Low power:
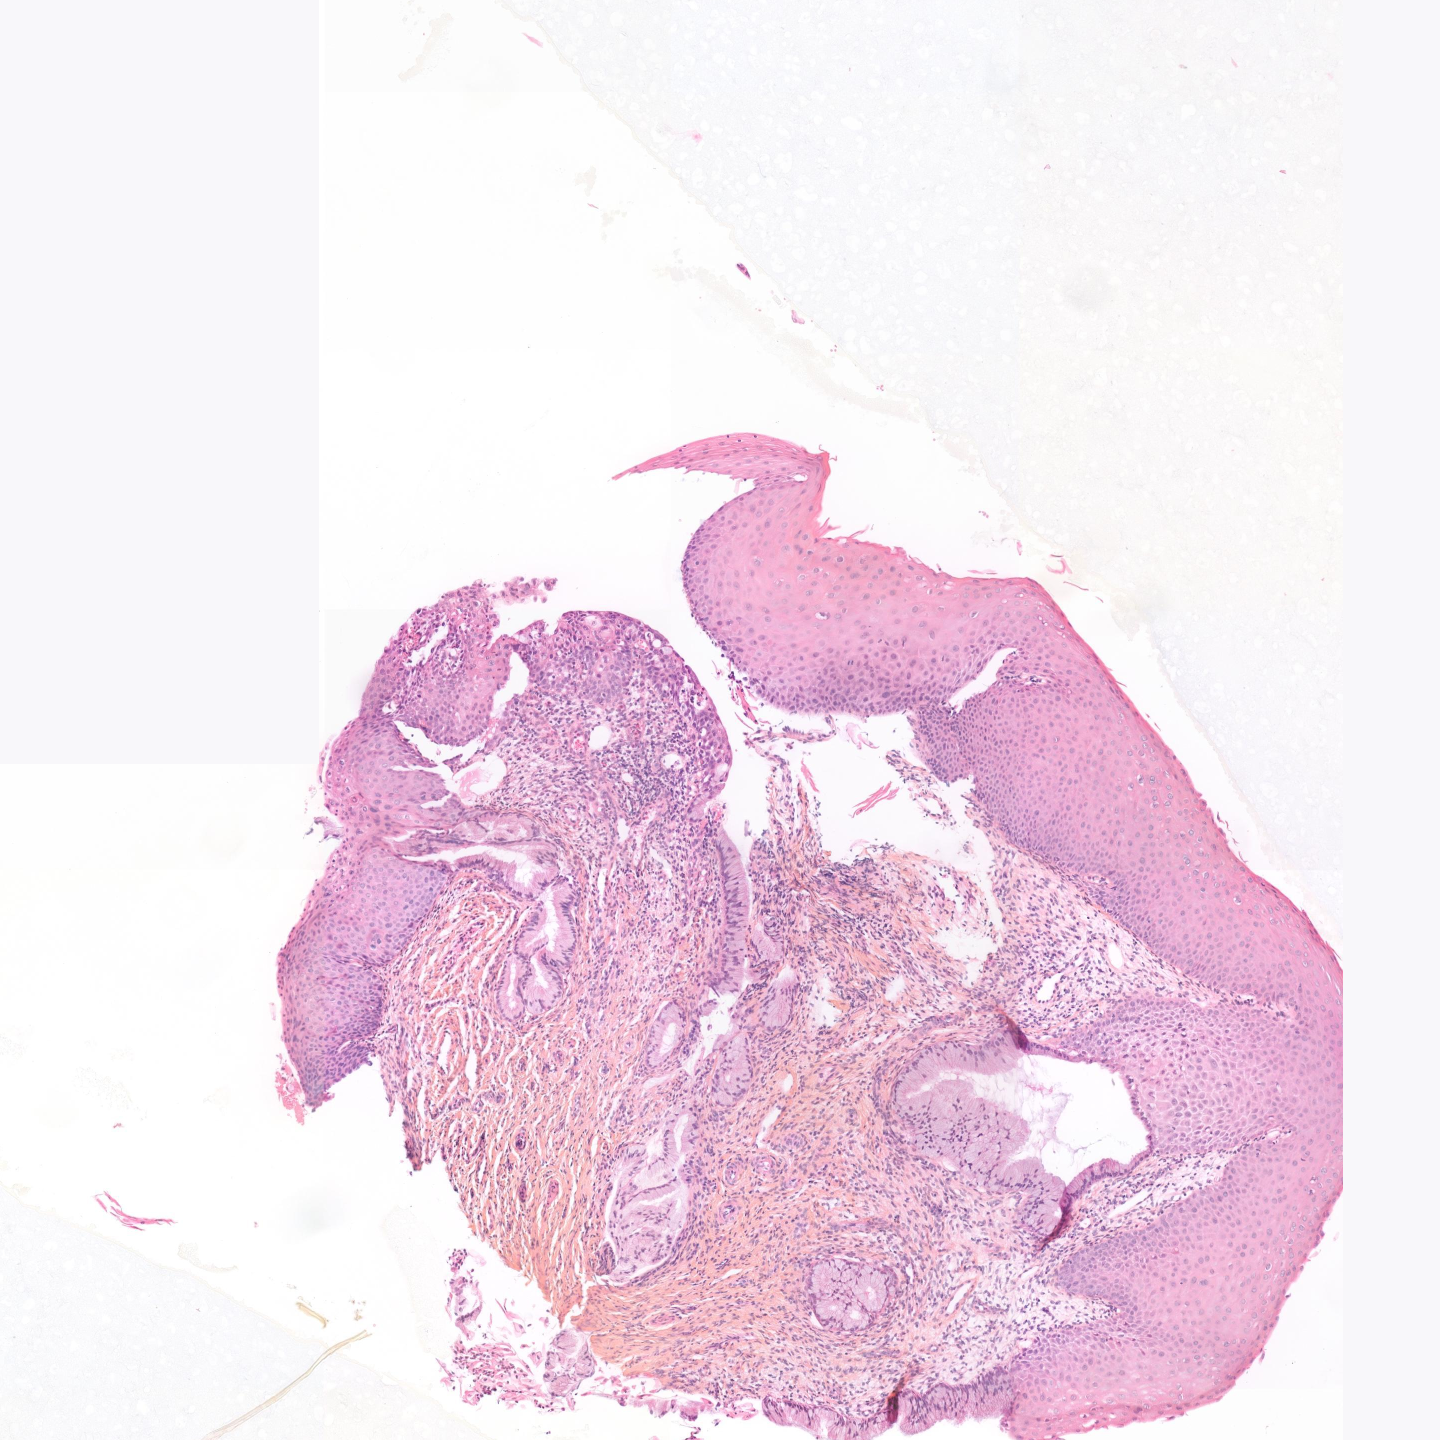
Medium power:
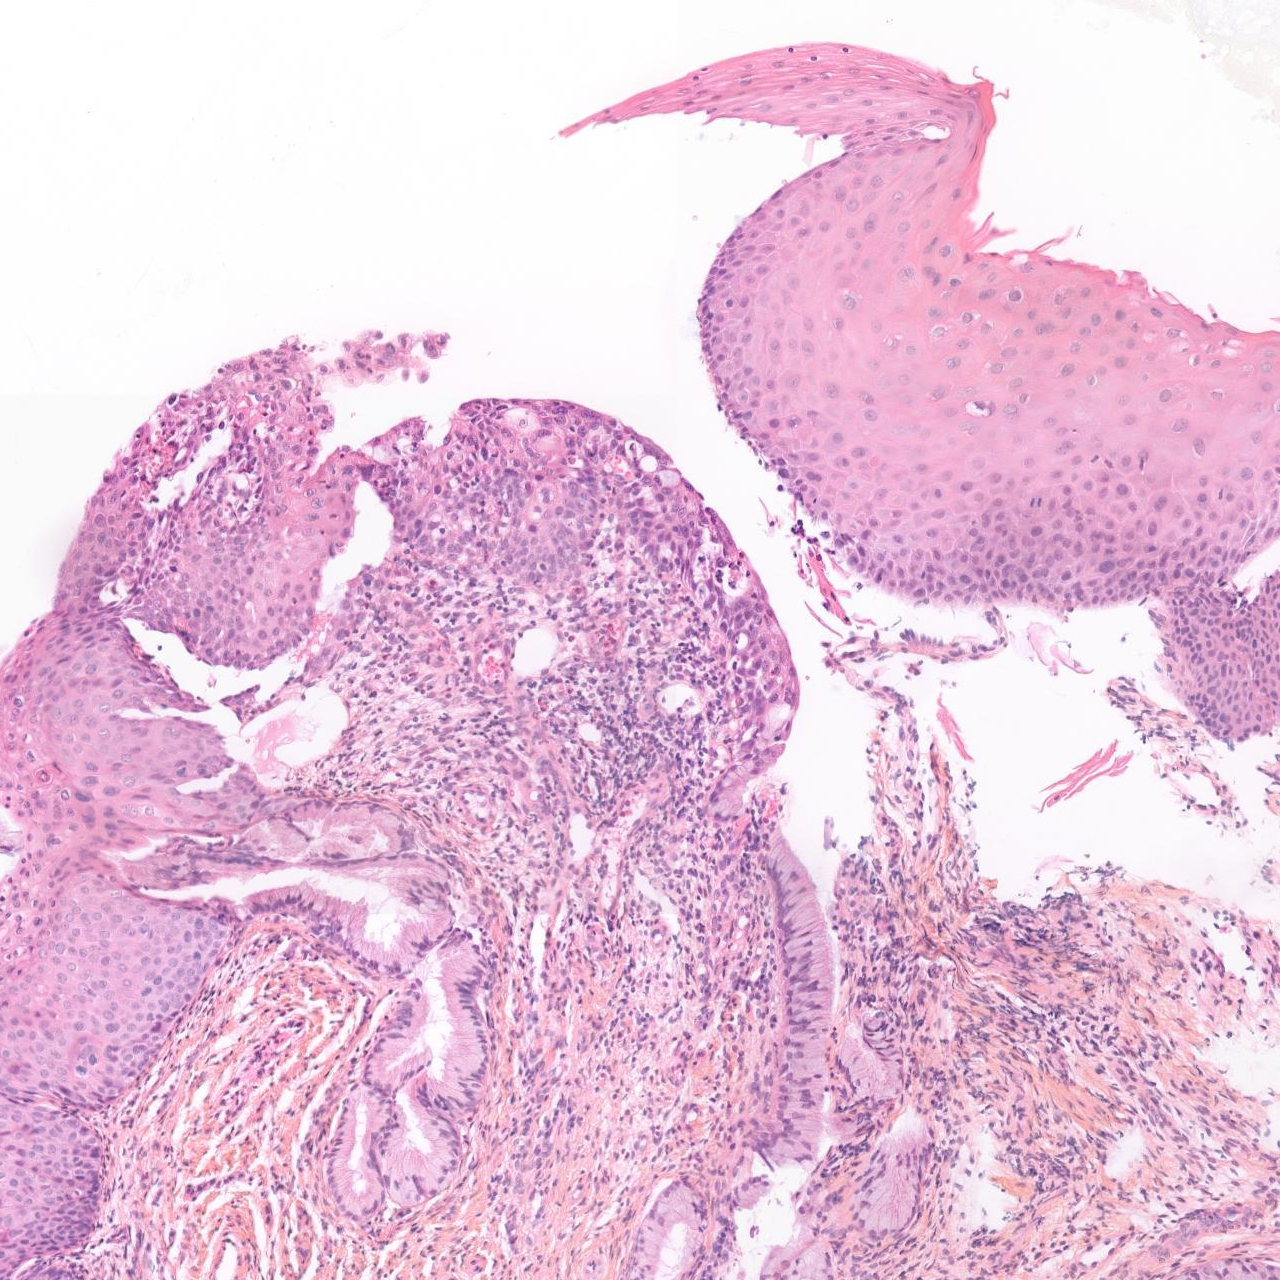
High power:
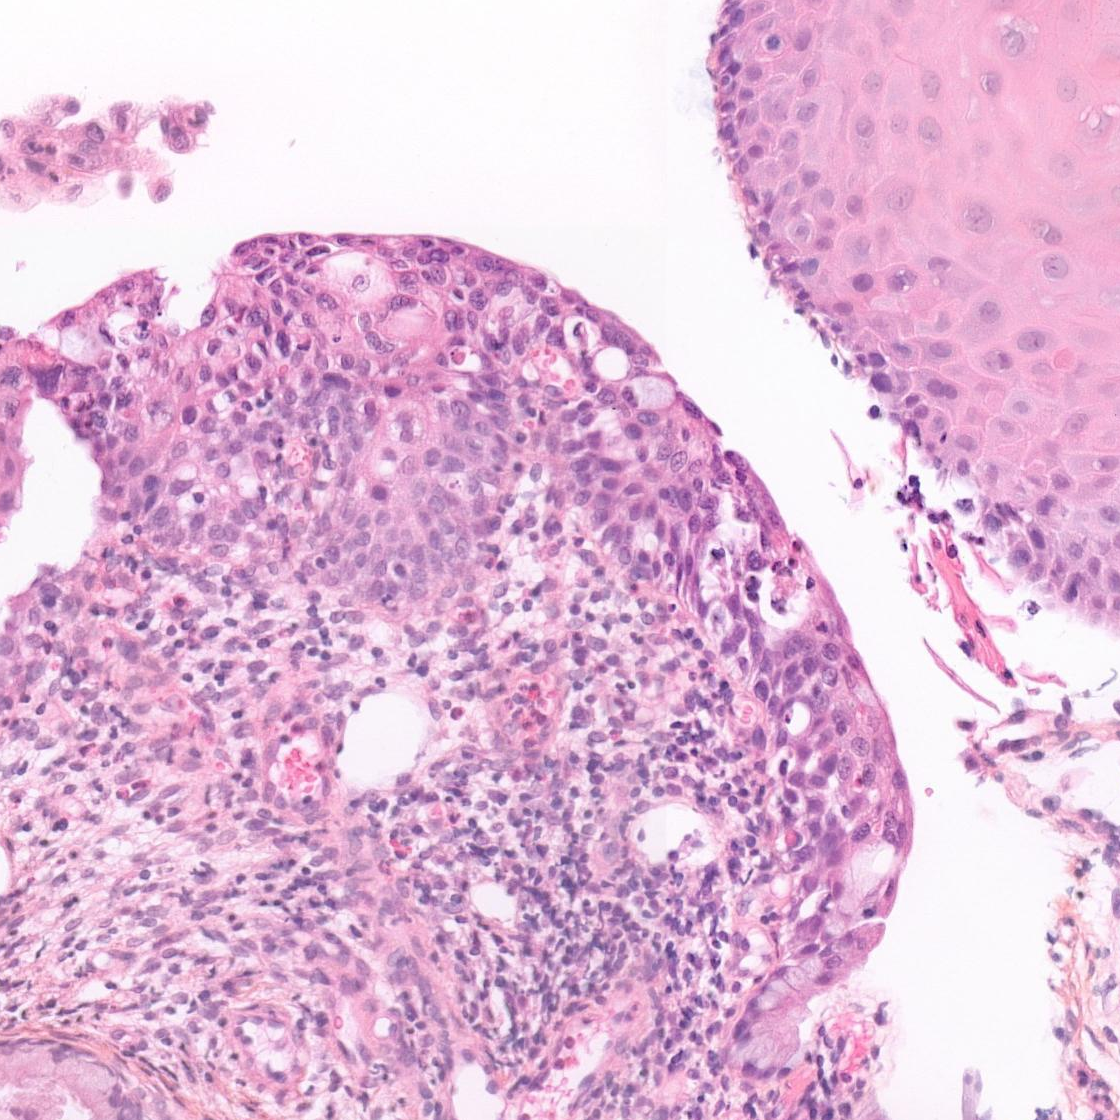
Cervical biopsy.
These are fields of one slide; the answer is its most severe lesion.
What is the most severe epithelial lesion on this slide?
Most severe finding on the slide: HSIL (high-grade squamous intraepithelial lesion).